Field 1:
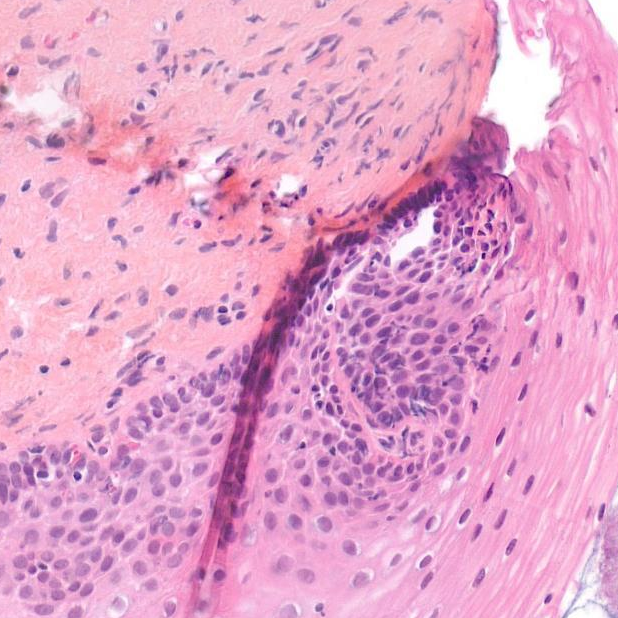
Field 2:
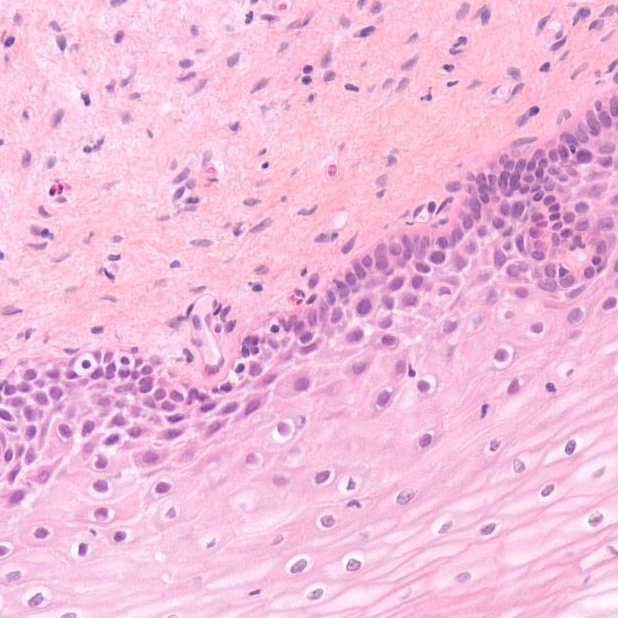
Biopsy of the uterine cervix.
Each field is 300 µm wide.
Field 1: benign.
Field 2: benign.